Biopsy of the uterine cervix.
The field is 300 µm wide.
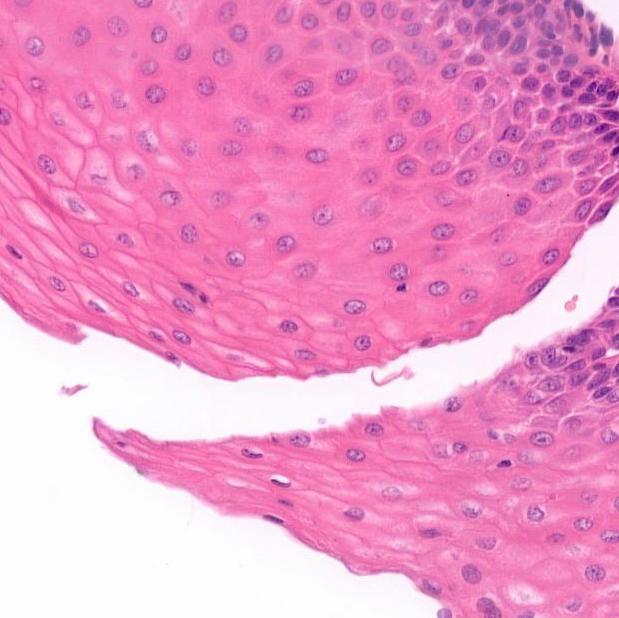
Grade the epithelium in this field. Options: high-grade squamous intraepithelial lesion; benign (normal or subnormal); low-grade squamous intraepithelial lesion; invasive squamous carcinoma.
Benign (normal or subnormal).